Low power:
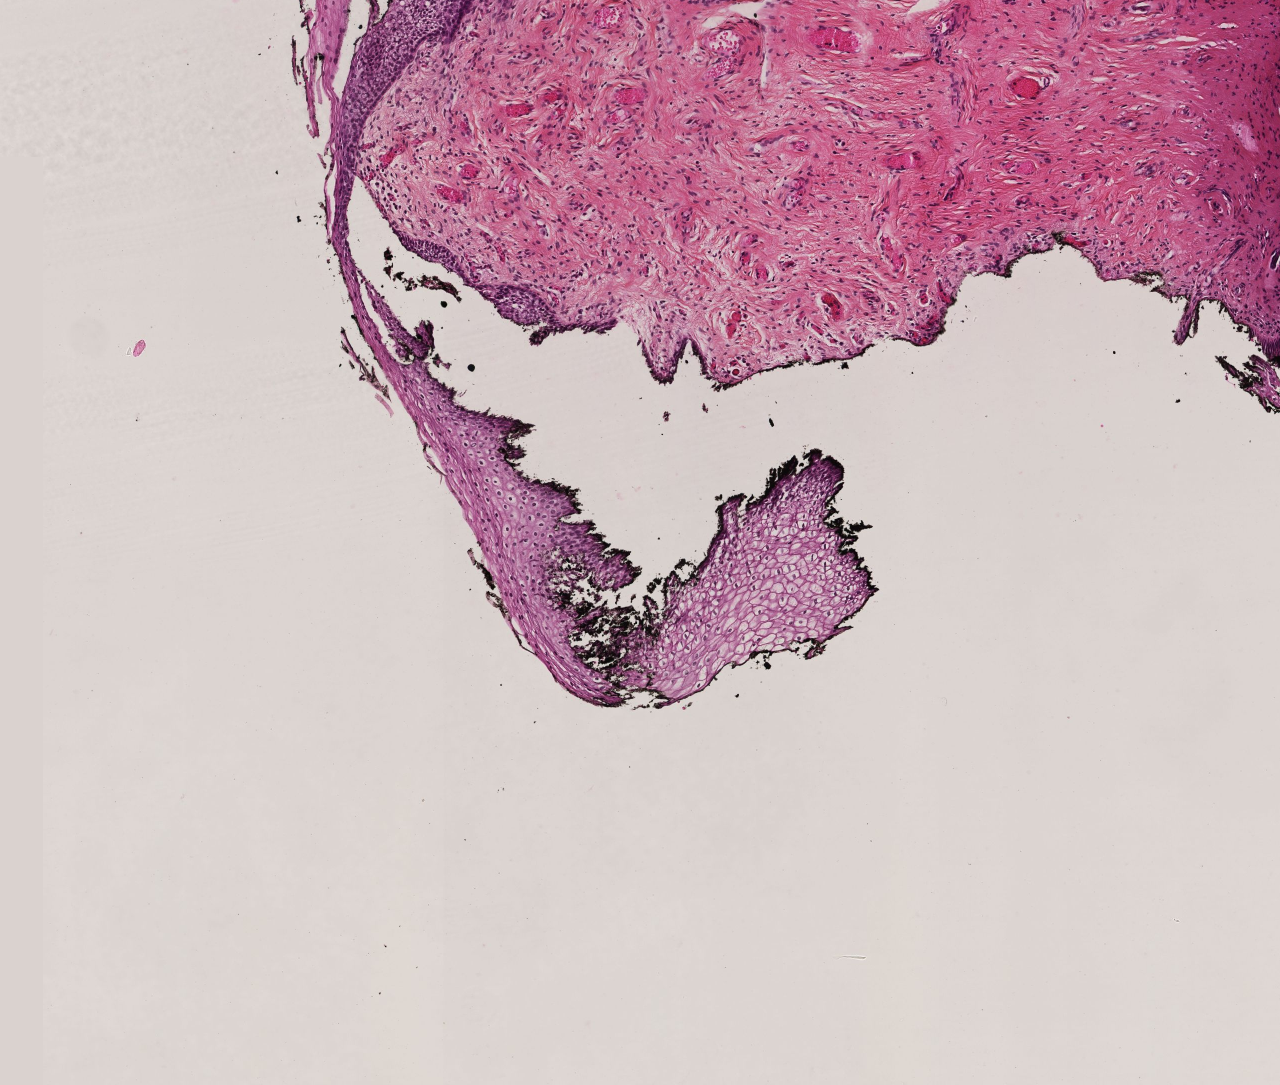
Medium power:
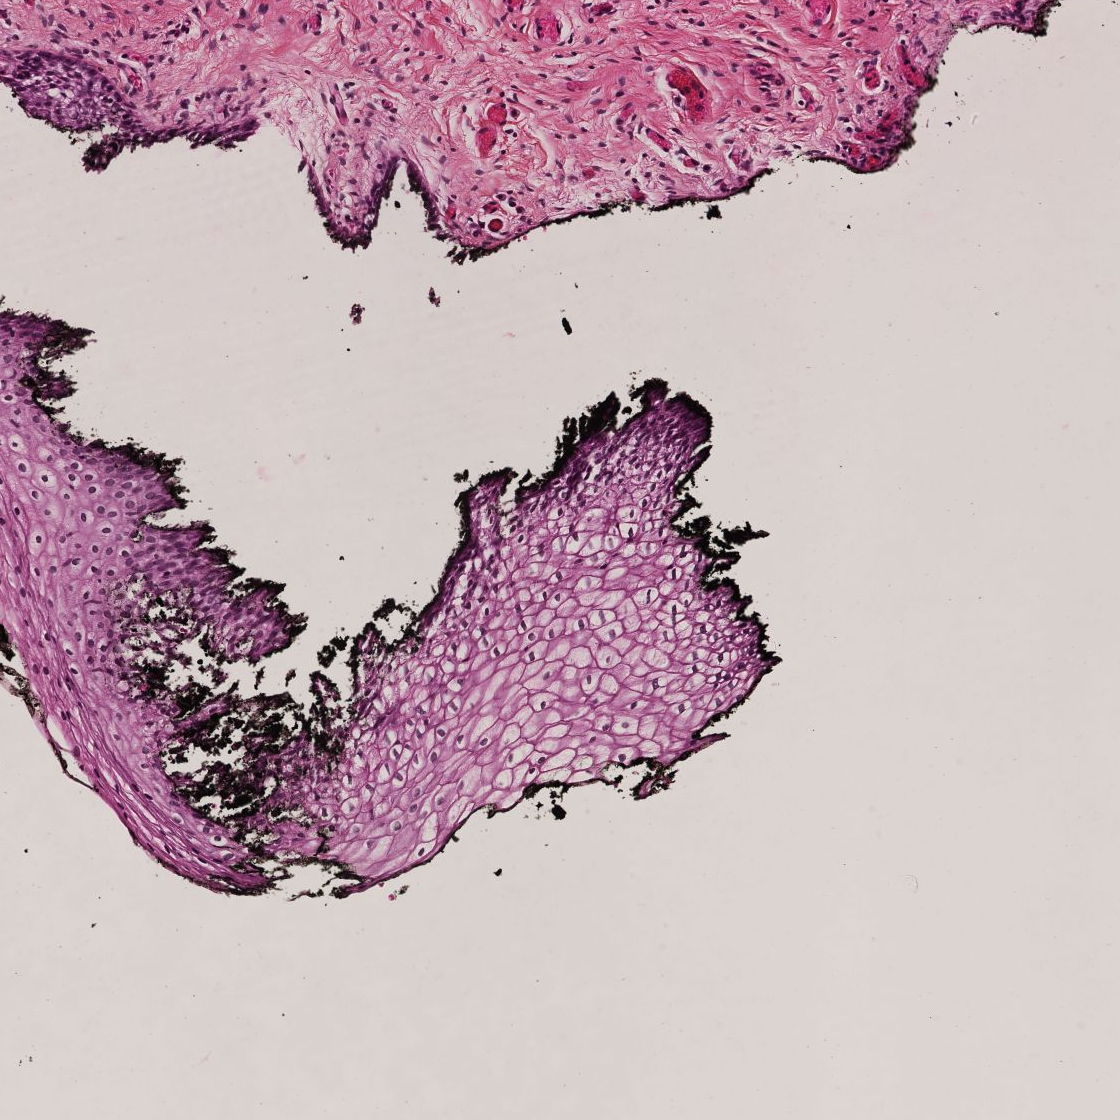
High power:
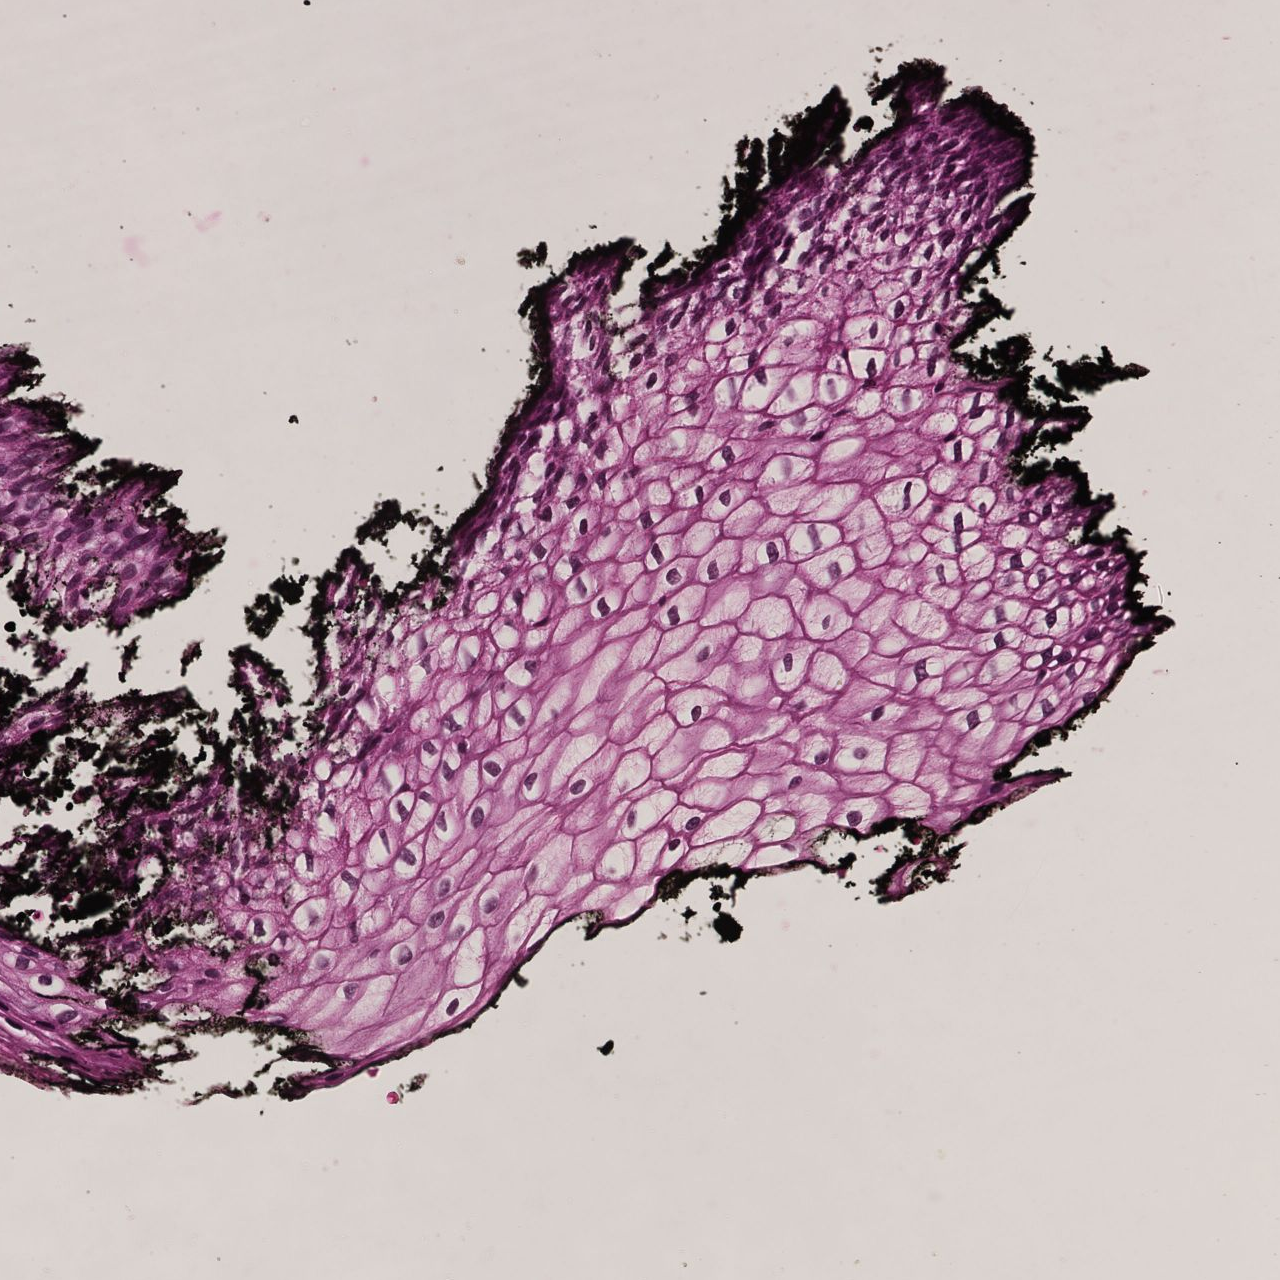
Cervical conization.
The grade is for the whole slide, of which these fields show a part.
Benign (normal or subnormal).